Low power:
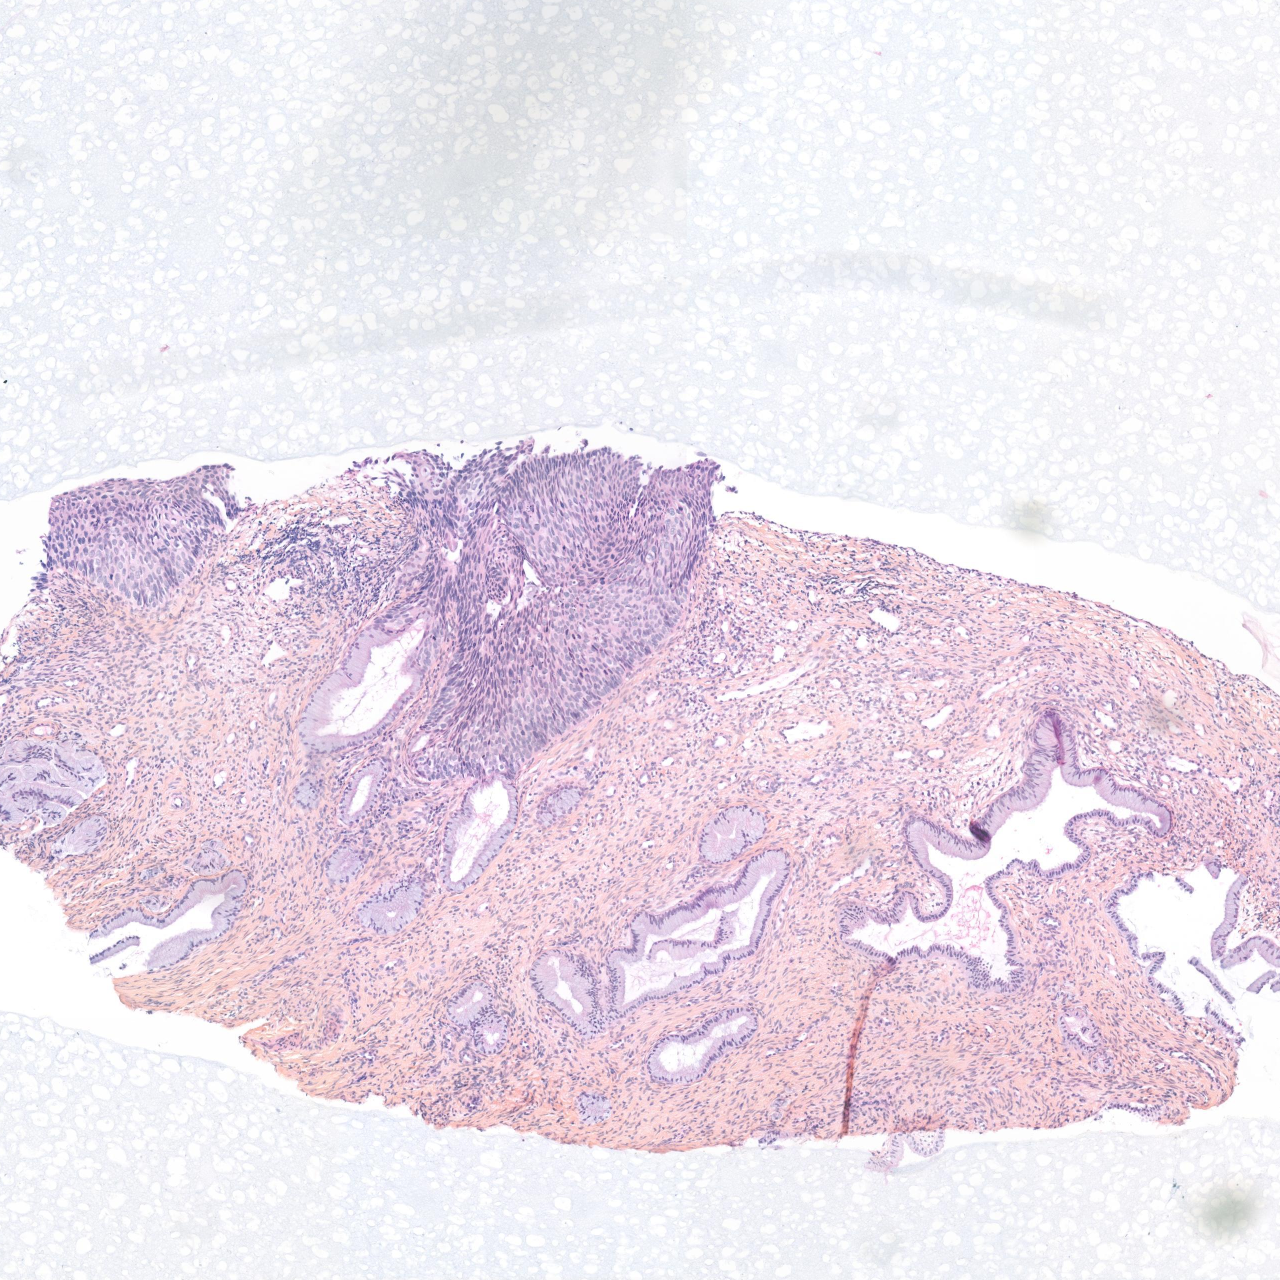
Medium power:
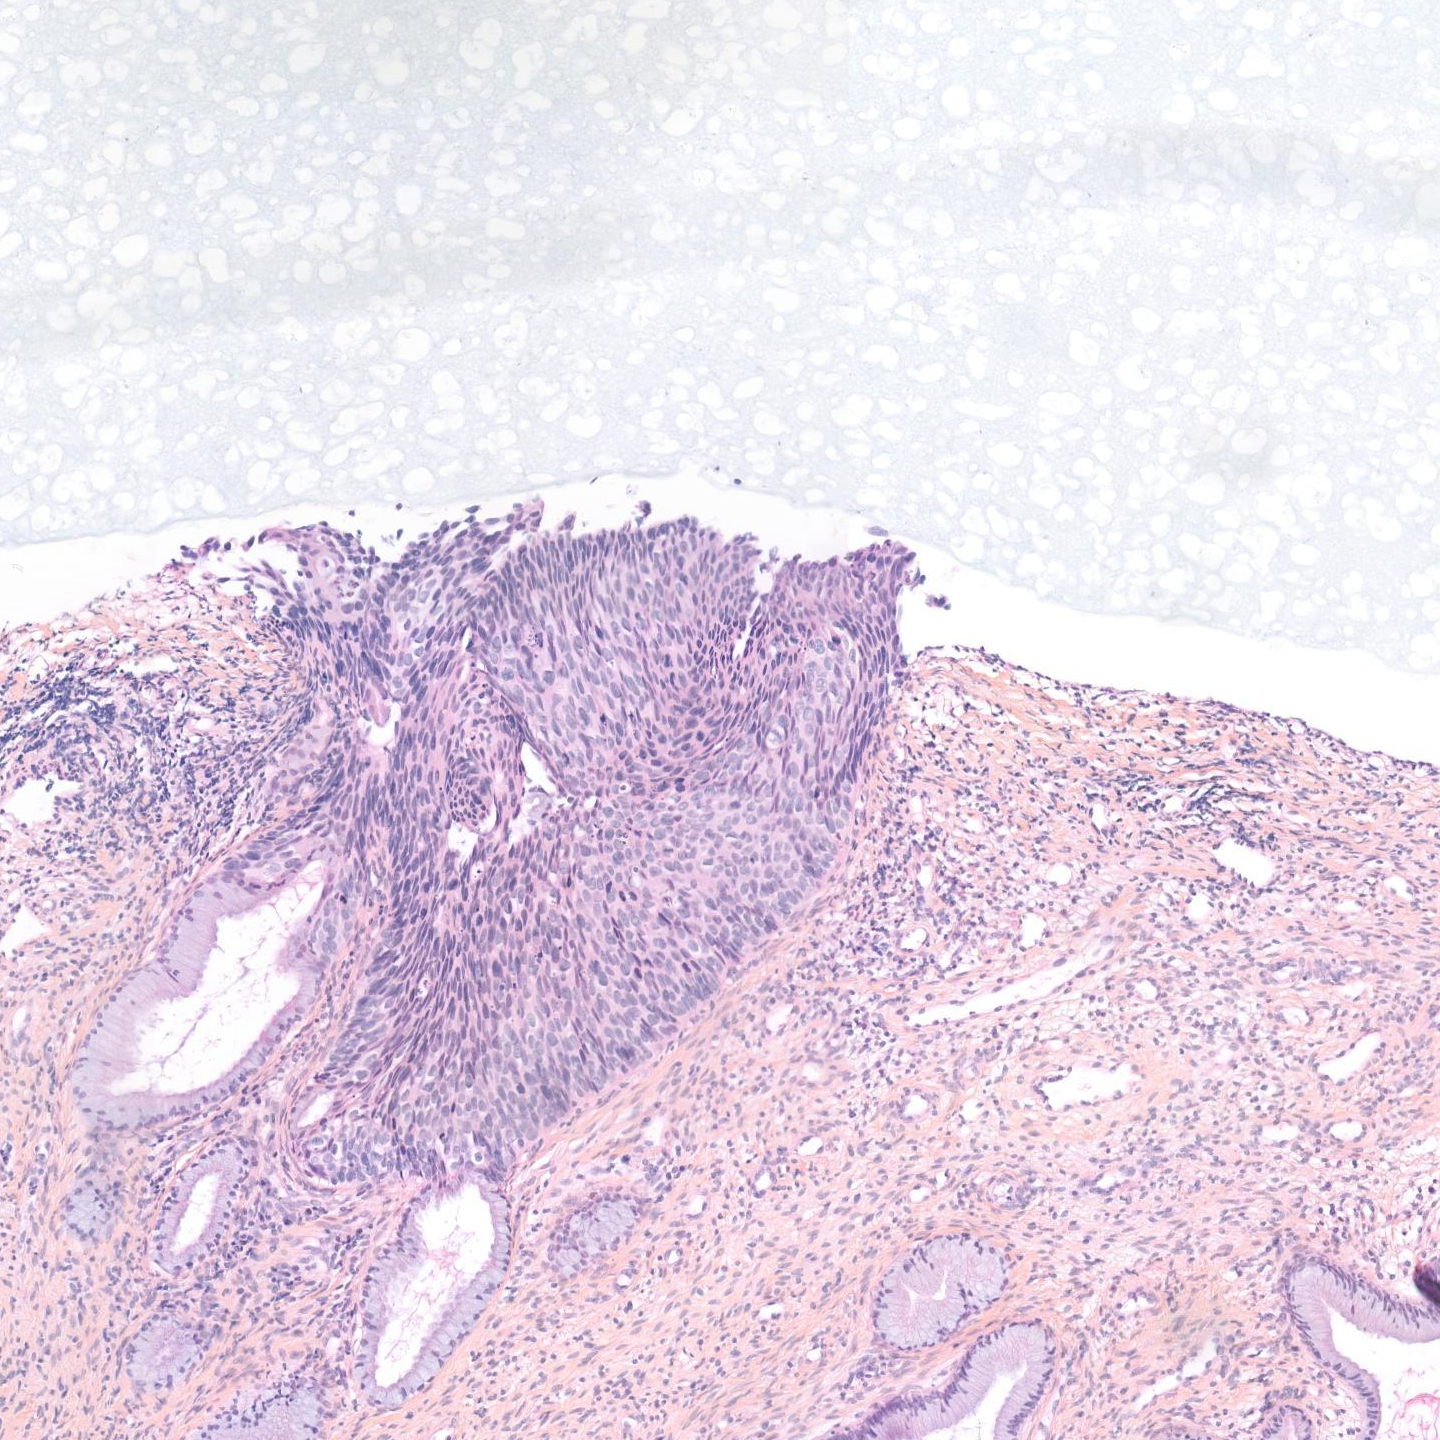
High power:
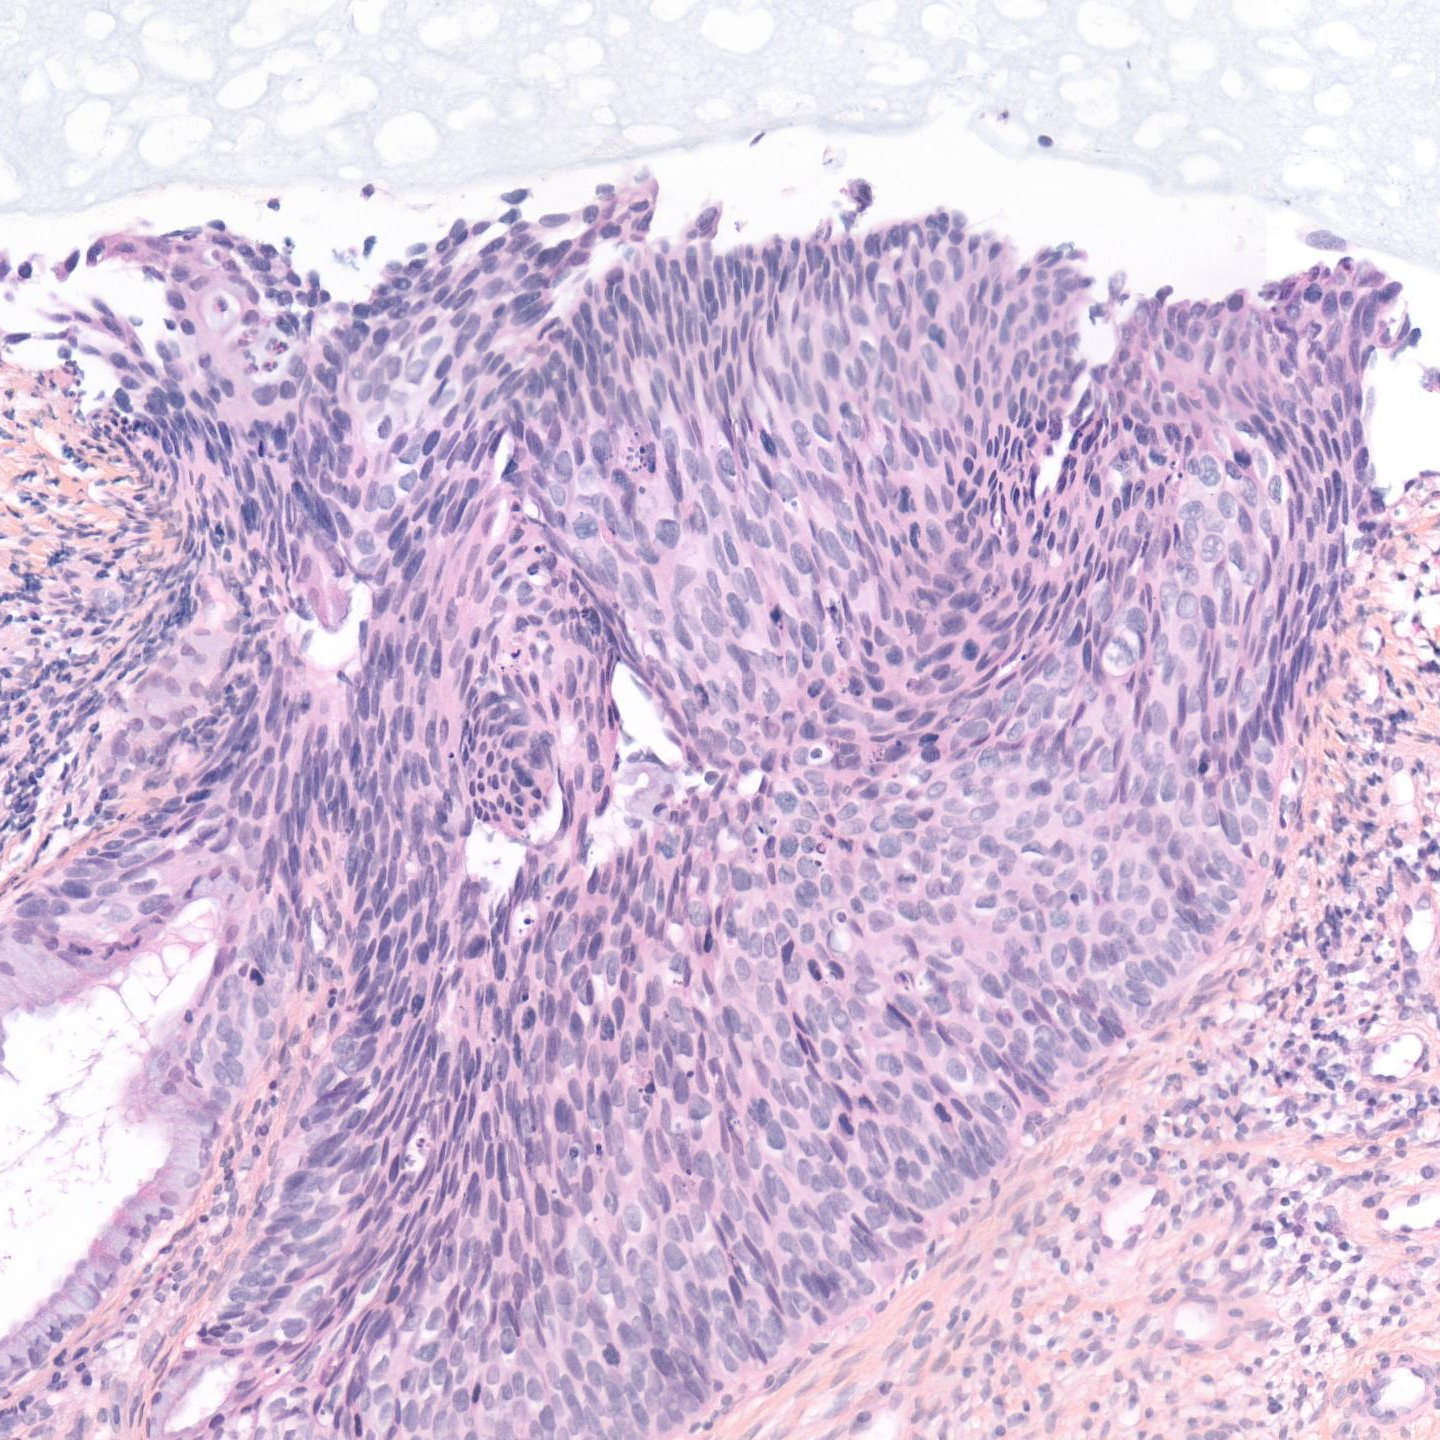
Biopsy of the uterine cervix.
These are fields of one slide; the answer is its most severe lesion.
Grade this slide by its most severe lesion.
Slide grade: HSIL (high-grade squamous intraepithelial lesion).